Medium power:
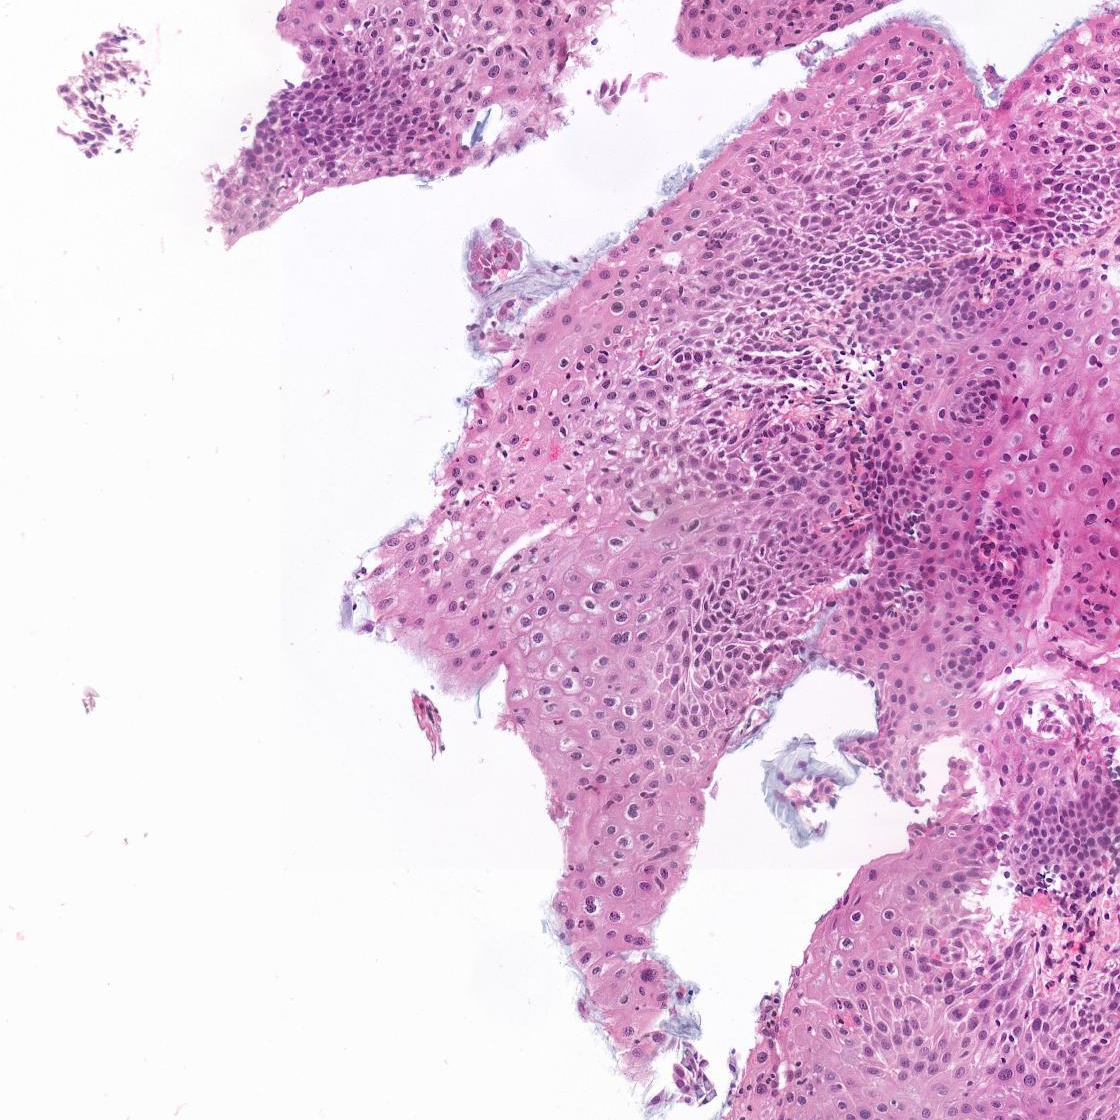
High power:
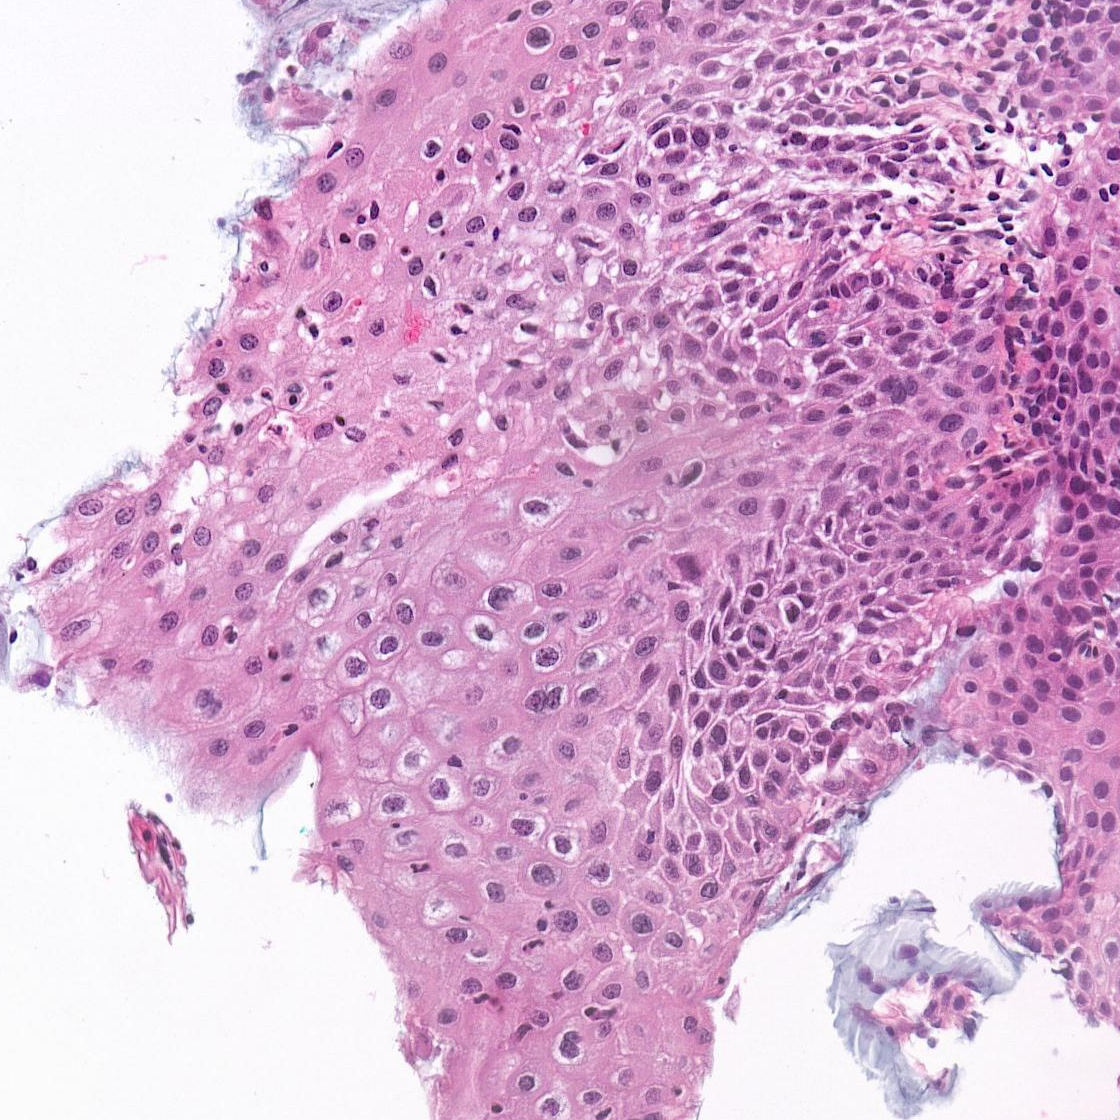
Cervical biopsy.
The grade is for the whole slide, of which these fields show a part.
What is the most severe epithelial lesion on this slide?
LSIL (low-grade squamous intraepithelial lesion).